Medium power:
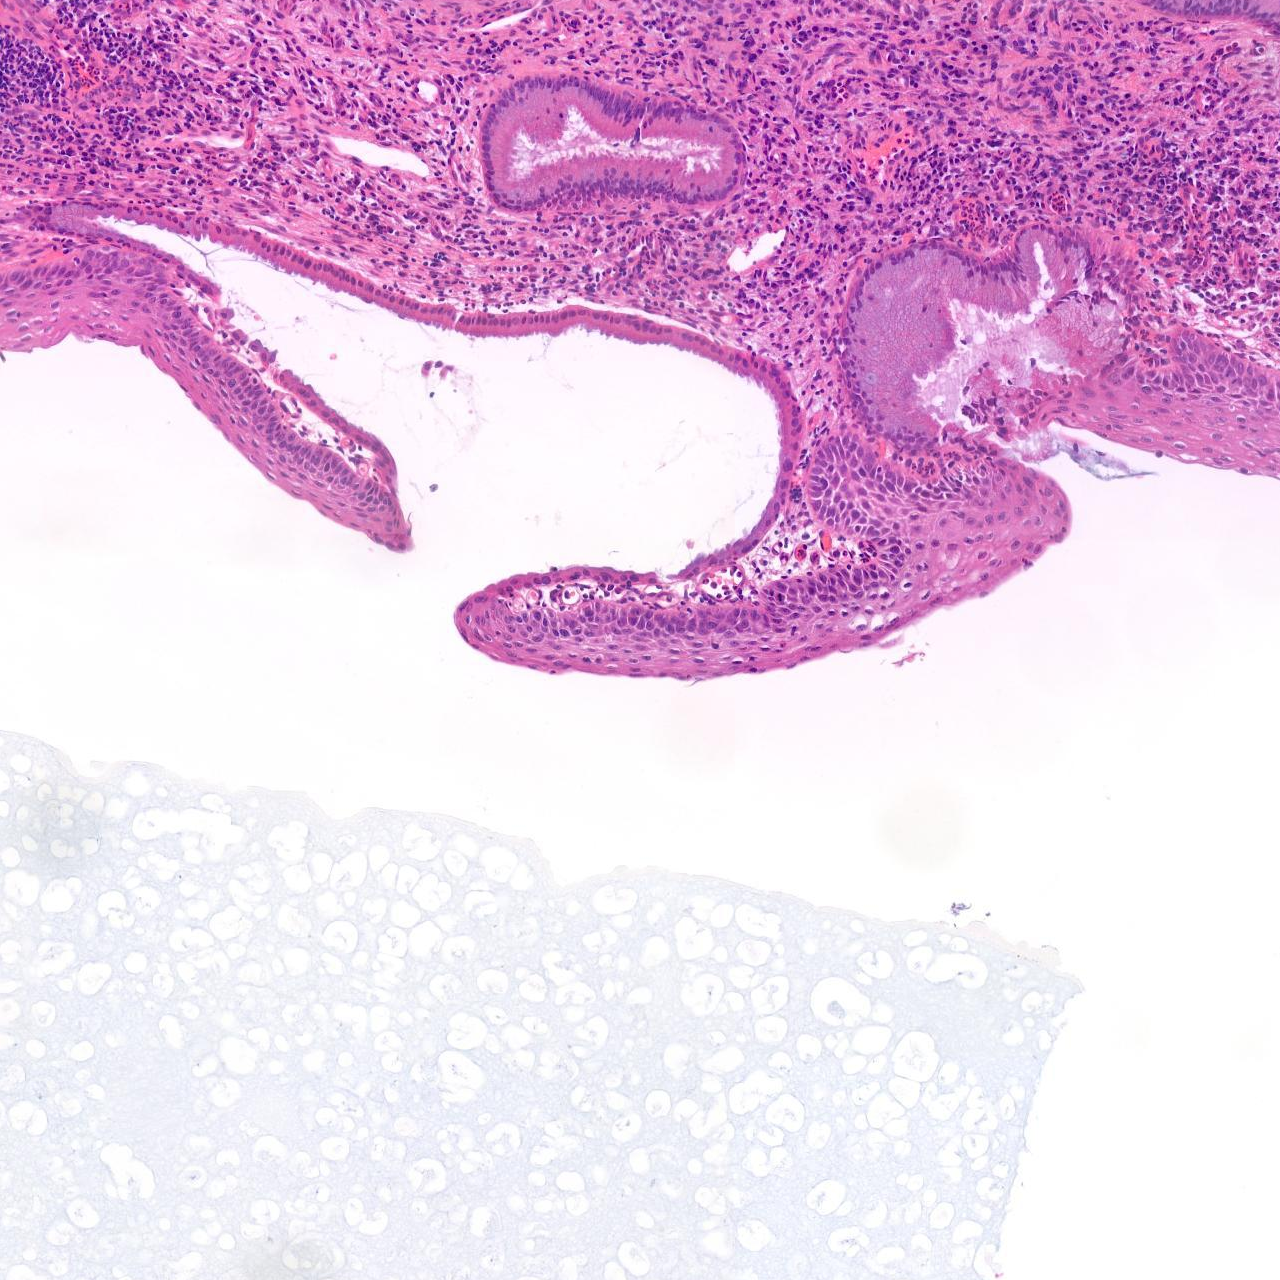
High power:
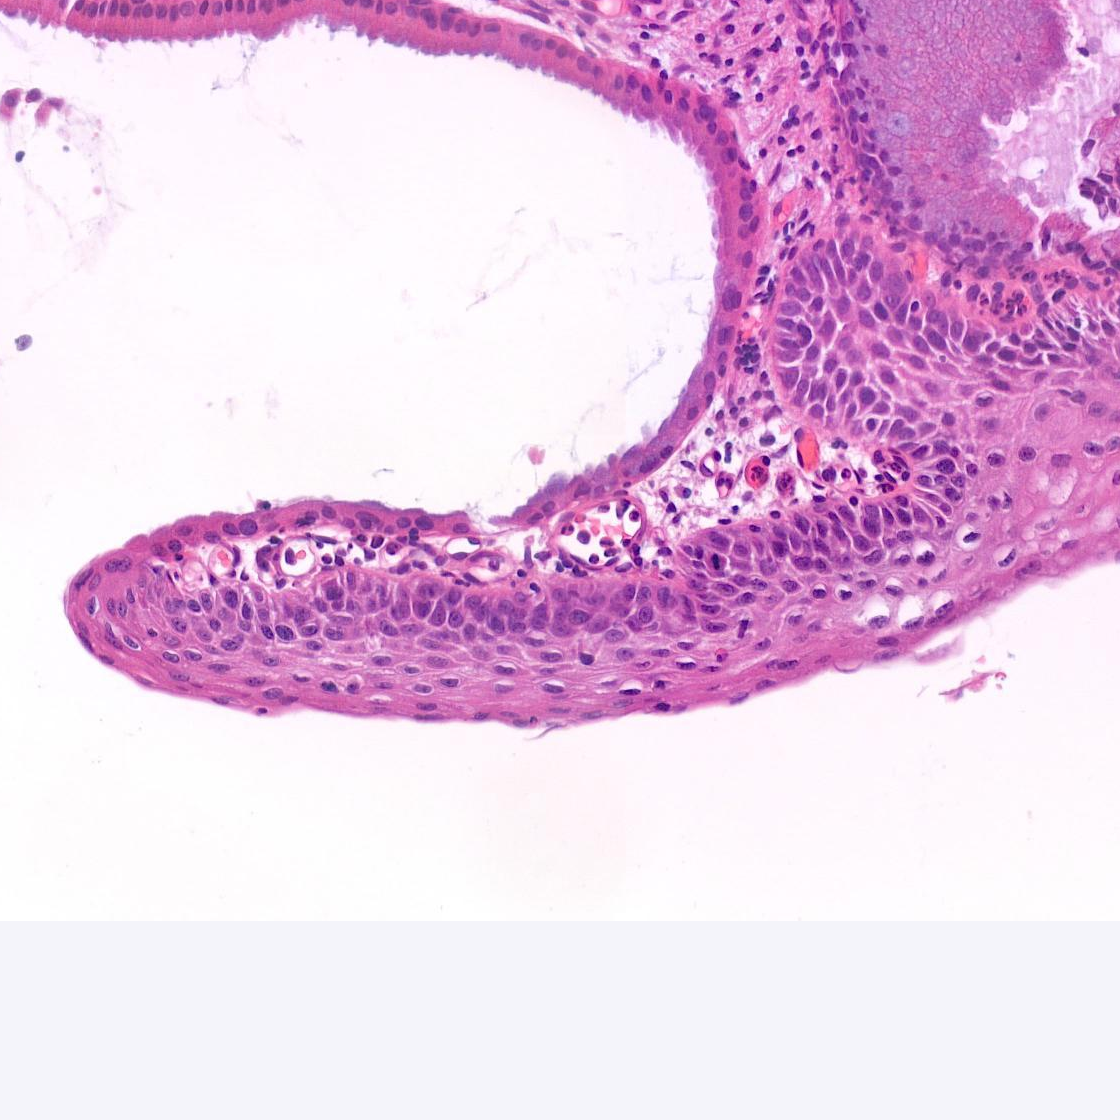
Cervical biopsy.
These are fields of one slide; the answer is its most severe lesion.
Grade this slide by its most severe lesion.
Slide grade: LSIL (low-grade squamous intraepithelial lesion).